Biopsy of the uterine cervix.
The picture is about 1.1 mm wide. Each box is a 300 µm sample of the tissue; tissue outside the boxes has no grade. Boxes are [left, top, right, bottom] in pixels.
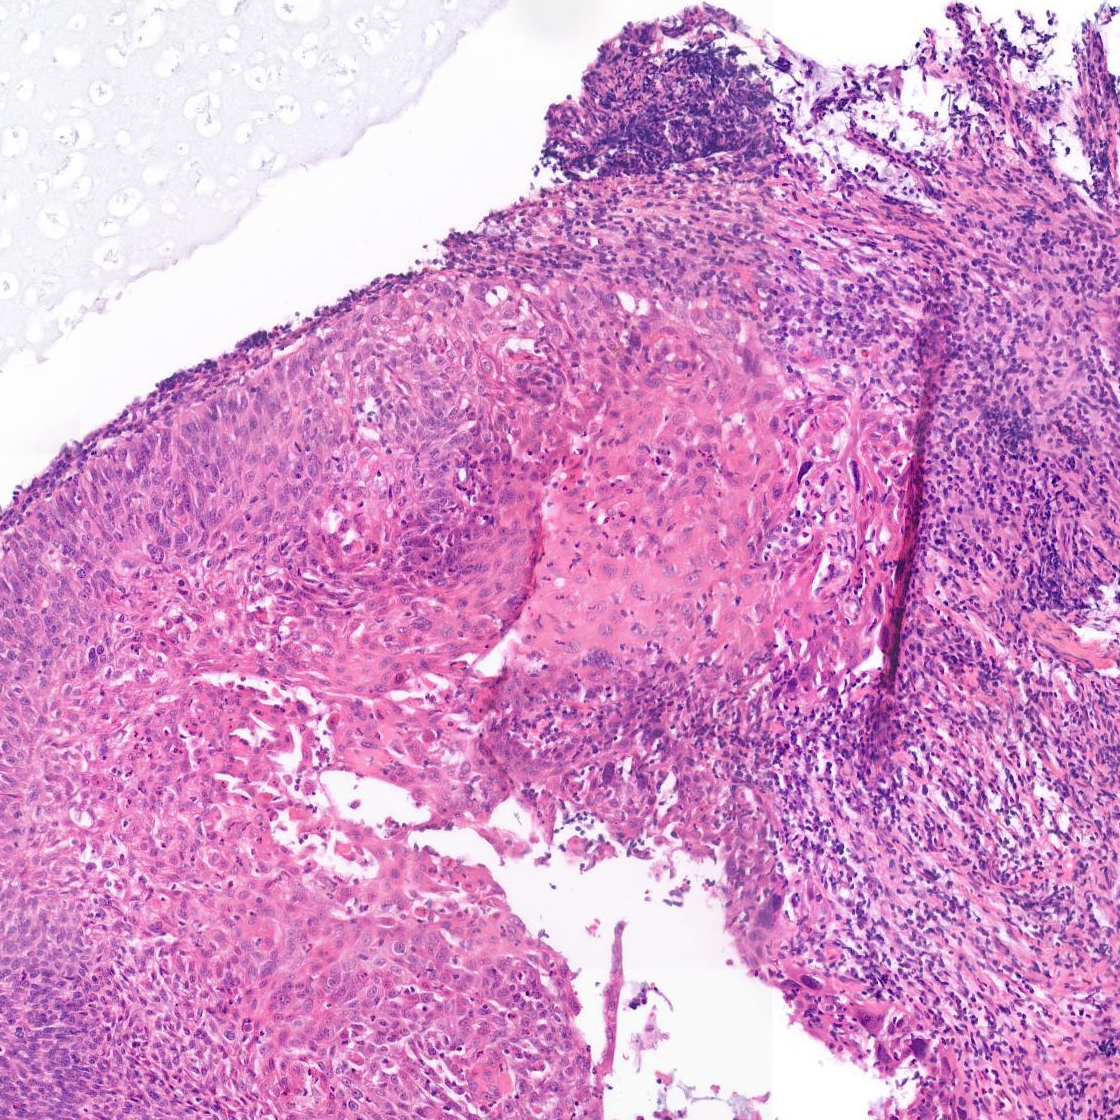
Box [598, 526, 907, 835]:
Invasive cancer (squamous carcinoma).
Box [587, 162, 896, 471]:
Invasive cancer (squamous carcinoma).